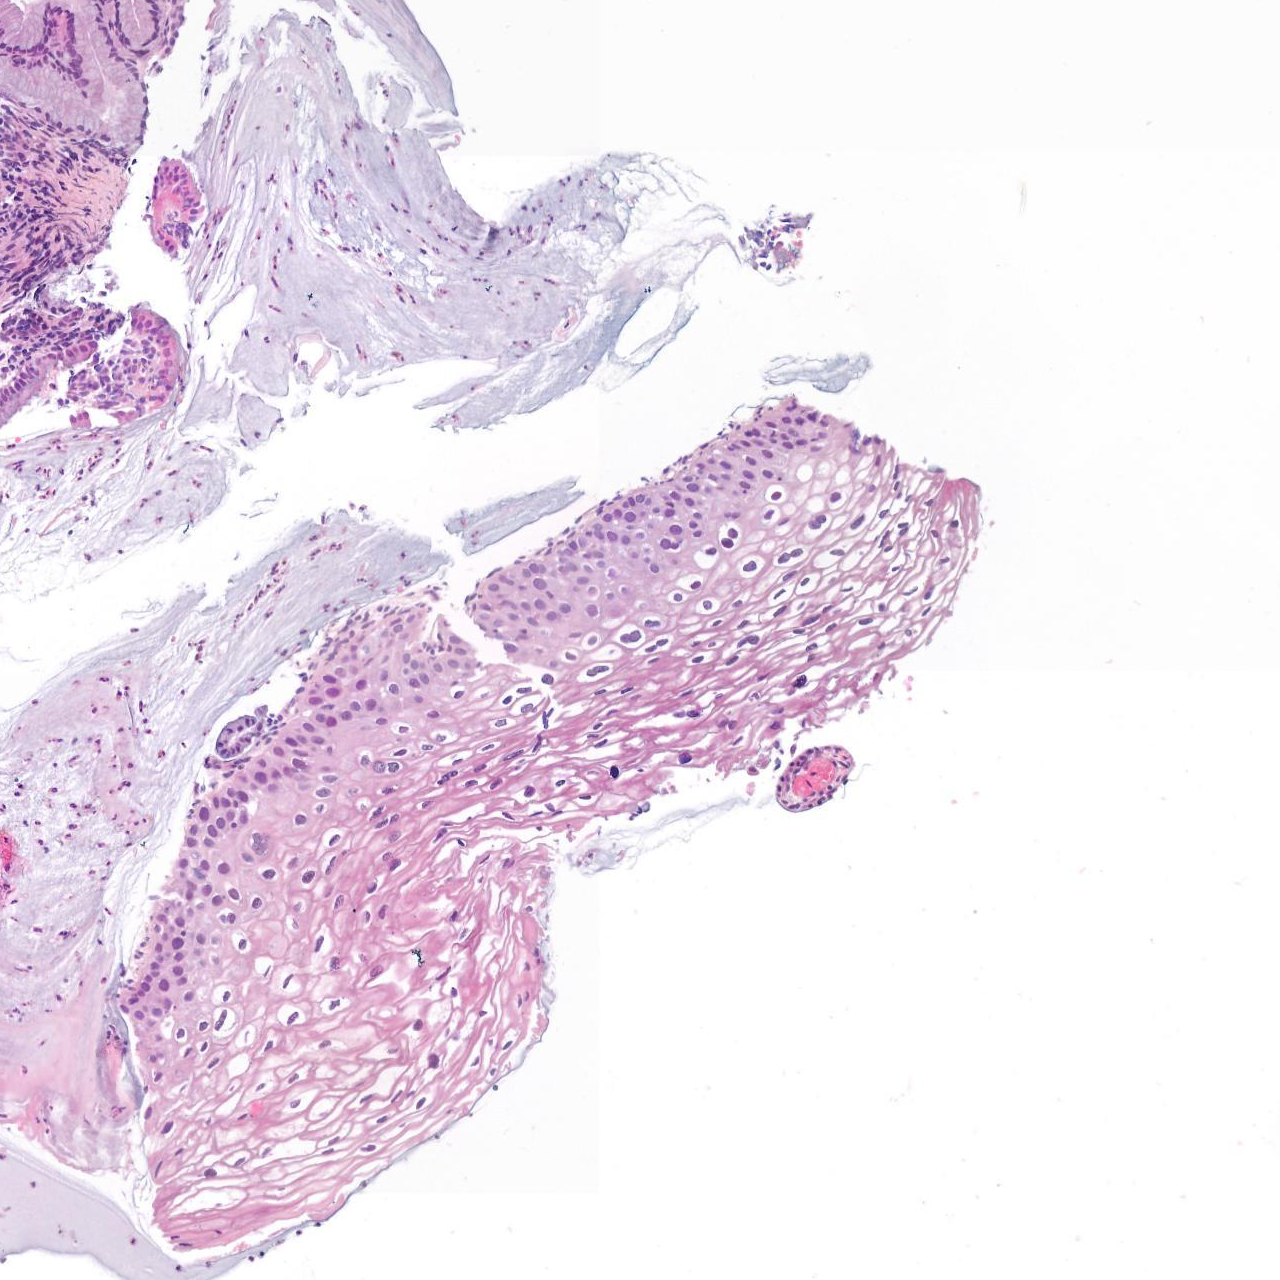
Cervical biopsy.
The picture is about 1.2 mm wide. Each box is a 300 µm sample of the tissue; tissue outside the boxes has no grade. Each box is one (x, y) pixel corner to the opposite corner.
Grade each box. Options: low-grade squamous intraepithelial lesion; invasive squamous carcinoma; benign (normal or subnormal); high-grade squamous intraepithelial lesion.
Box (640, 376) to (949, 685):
Low-grade squamous intraepithelial lesion.